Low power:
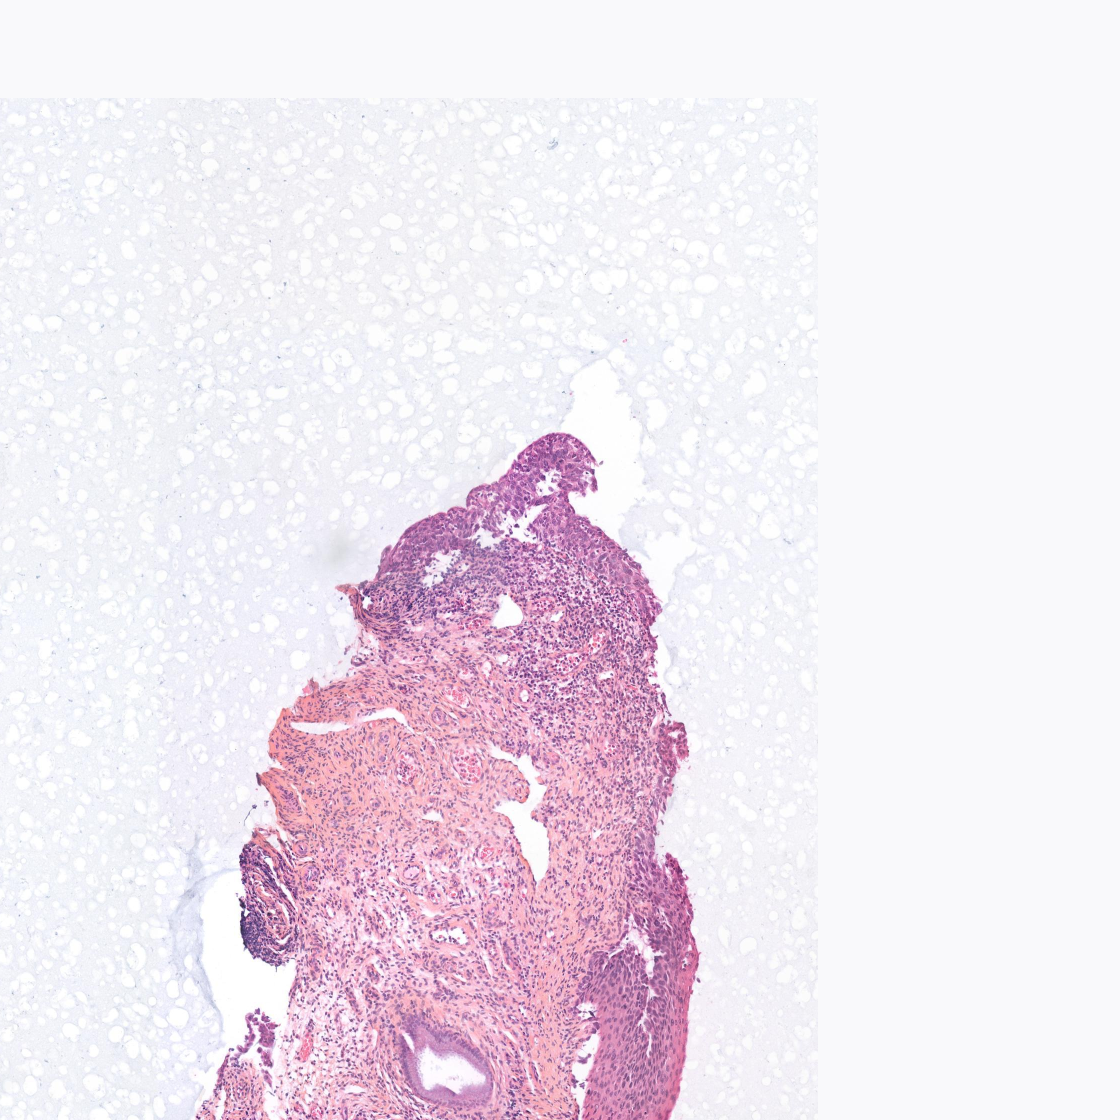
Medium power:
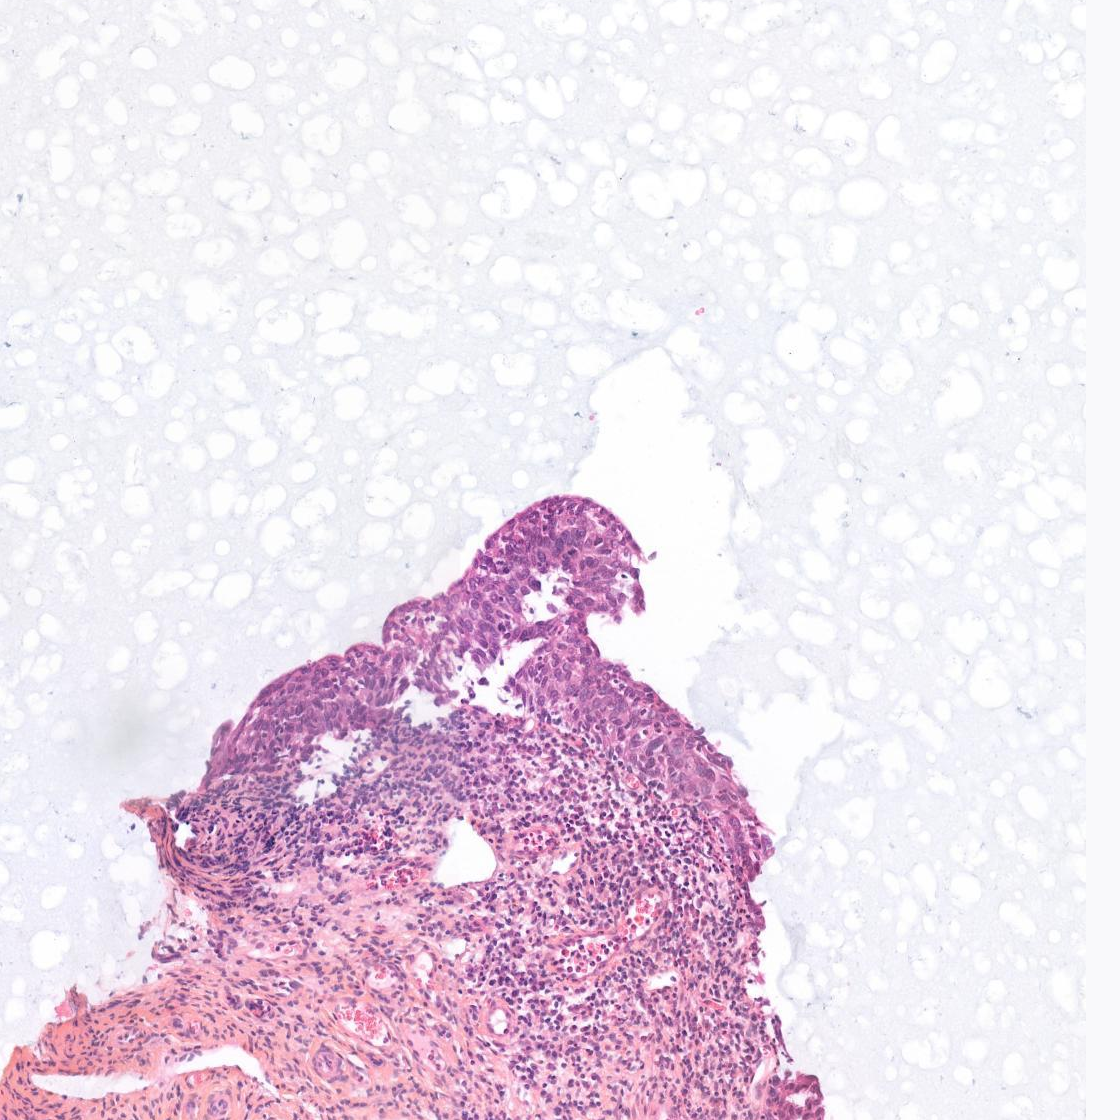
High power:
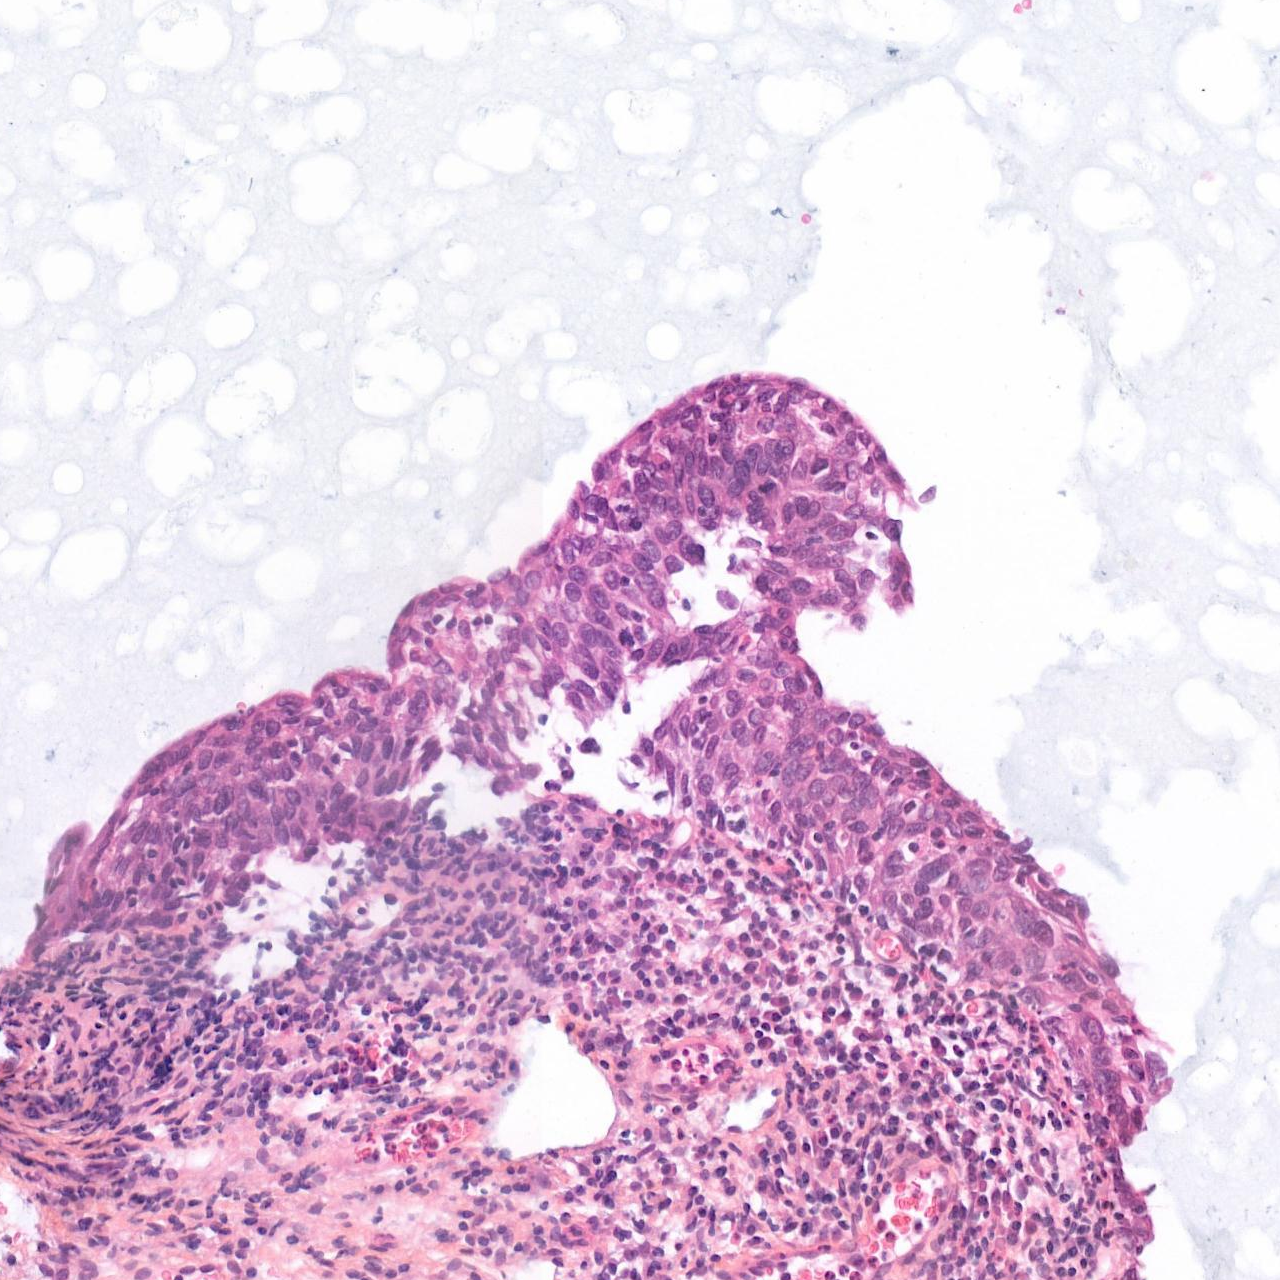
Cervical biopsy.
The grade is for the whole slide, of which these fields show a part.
Slide grade: HSIL (high-grade squamous intraepithelial lesion).